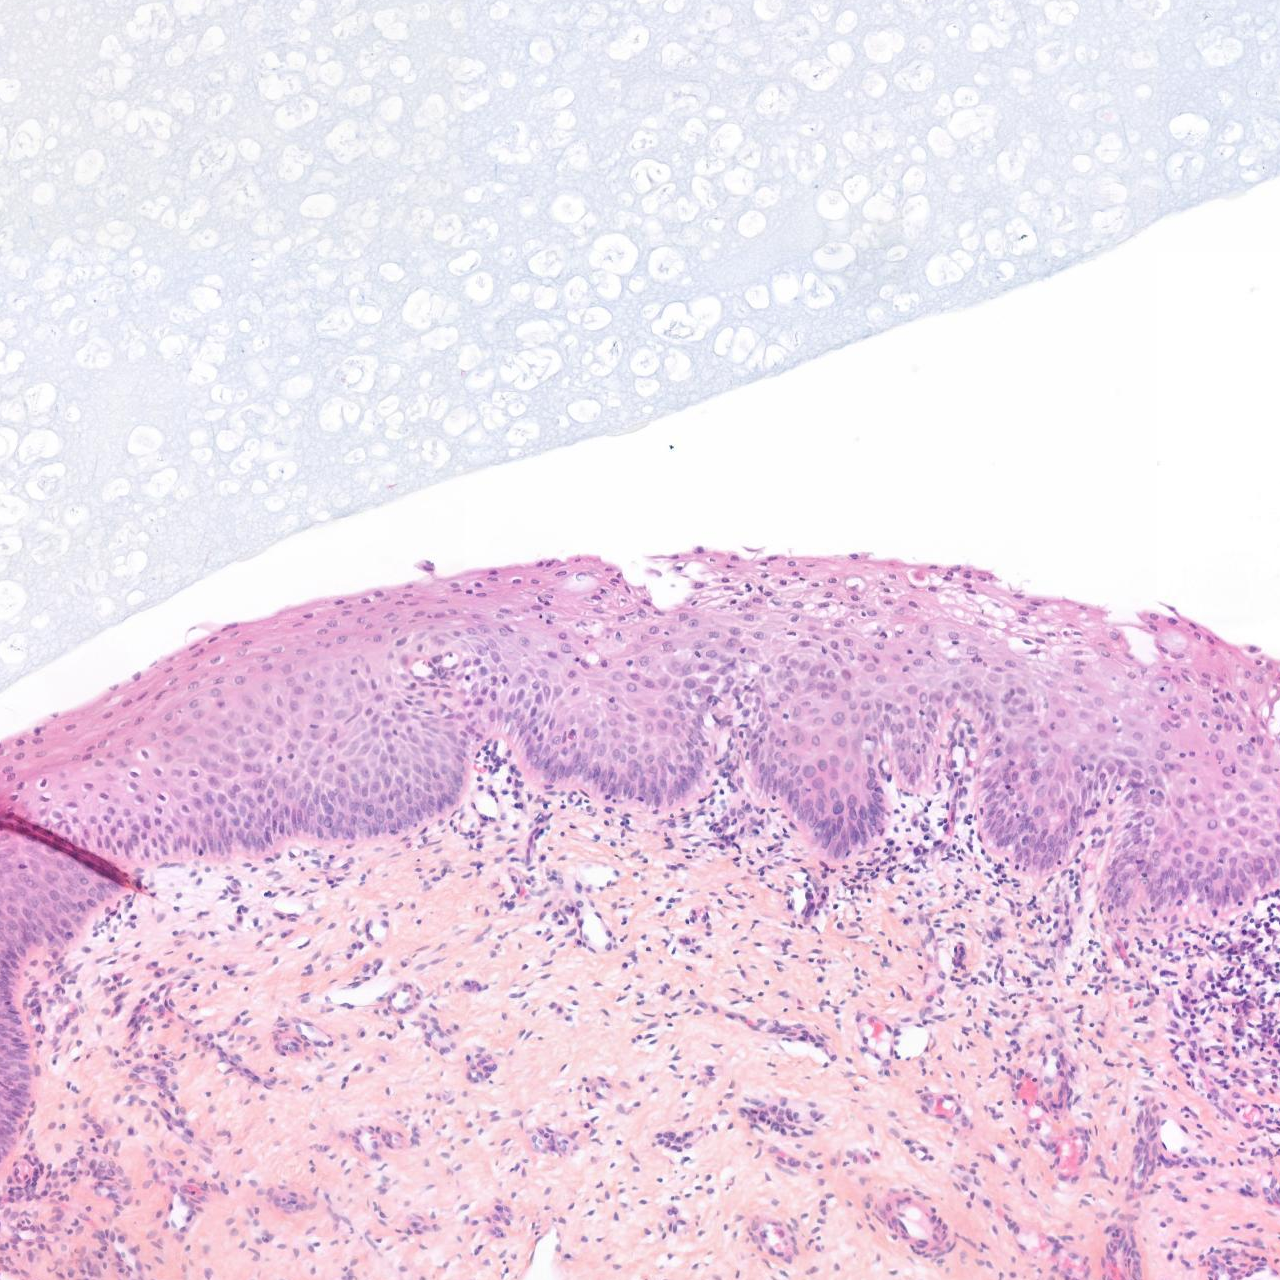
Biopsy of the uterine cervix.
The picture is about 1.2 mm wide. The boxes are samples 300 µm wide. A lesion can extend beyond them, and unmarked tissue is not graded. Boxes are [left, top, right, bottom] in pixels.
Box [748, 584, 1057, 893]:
Benign.
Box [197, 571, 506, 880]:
Benign.